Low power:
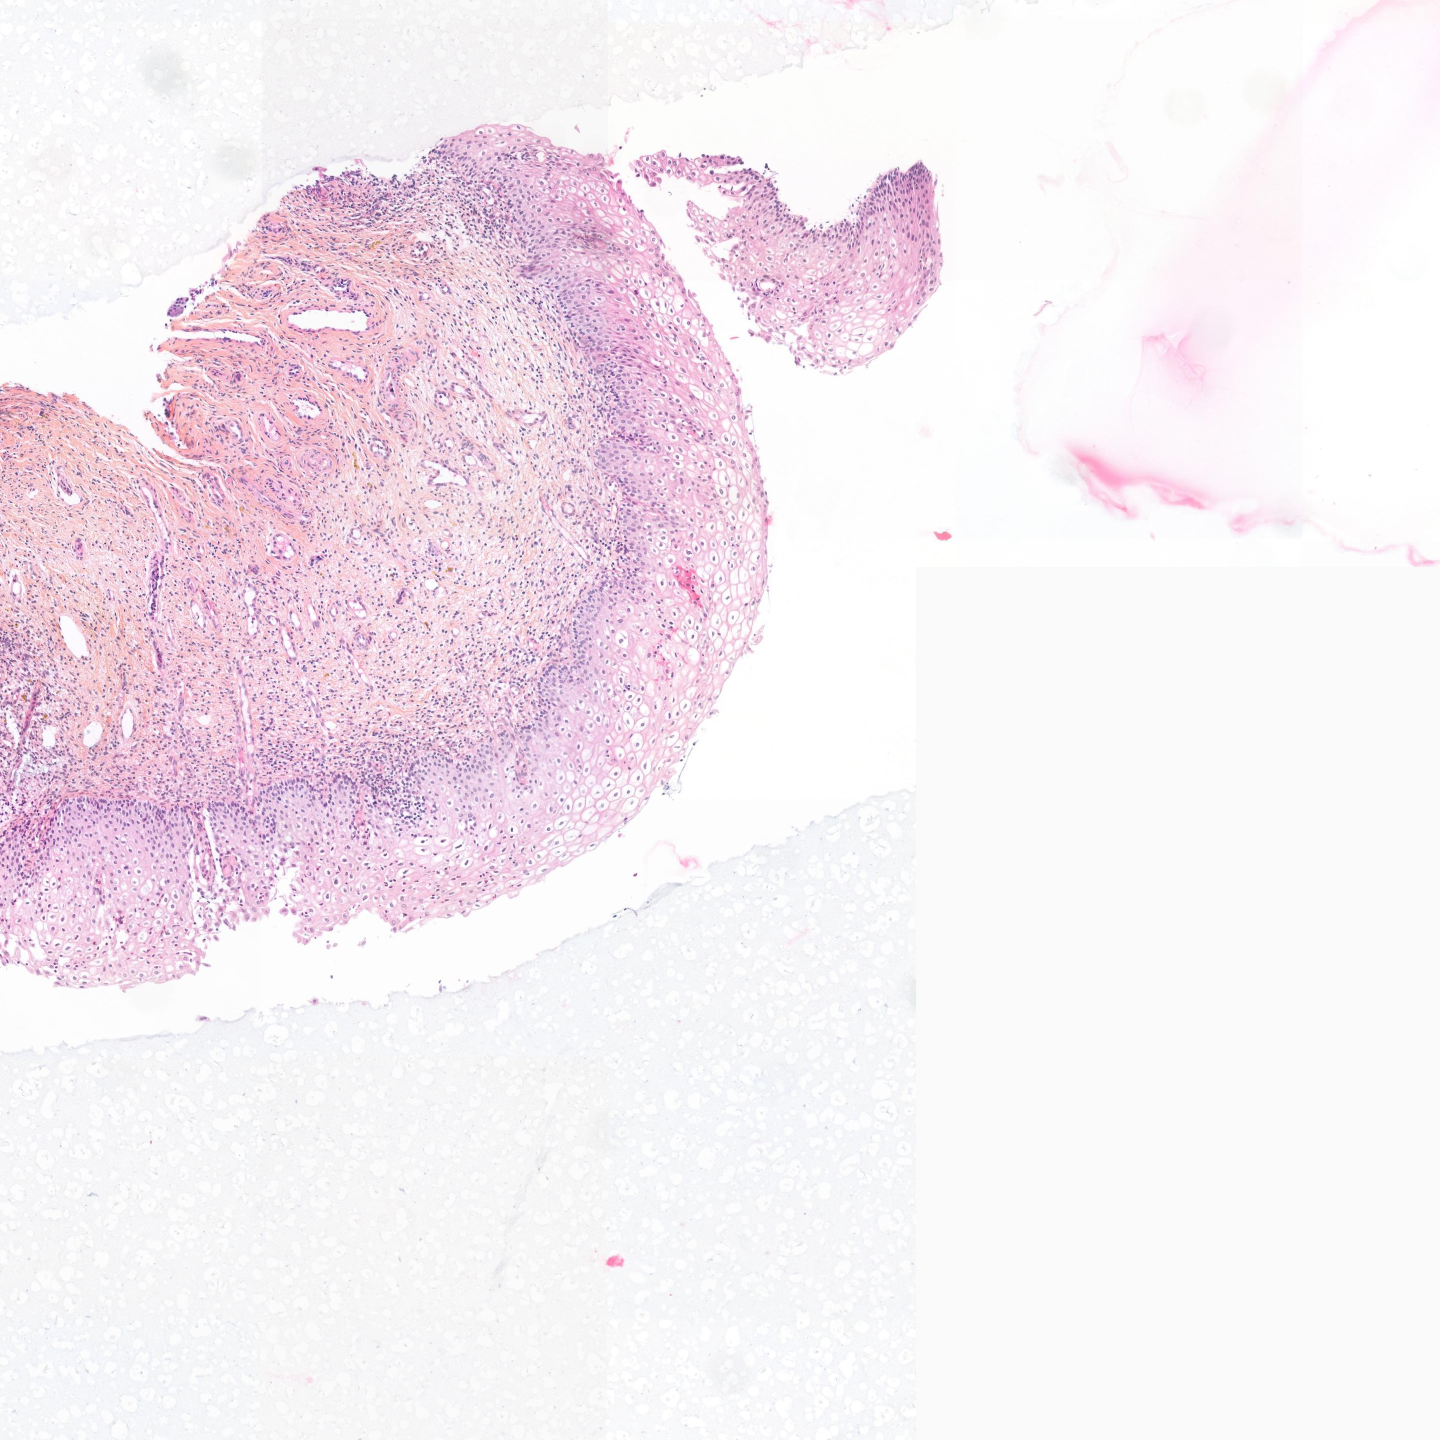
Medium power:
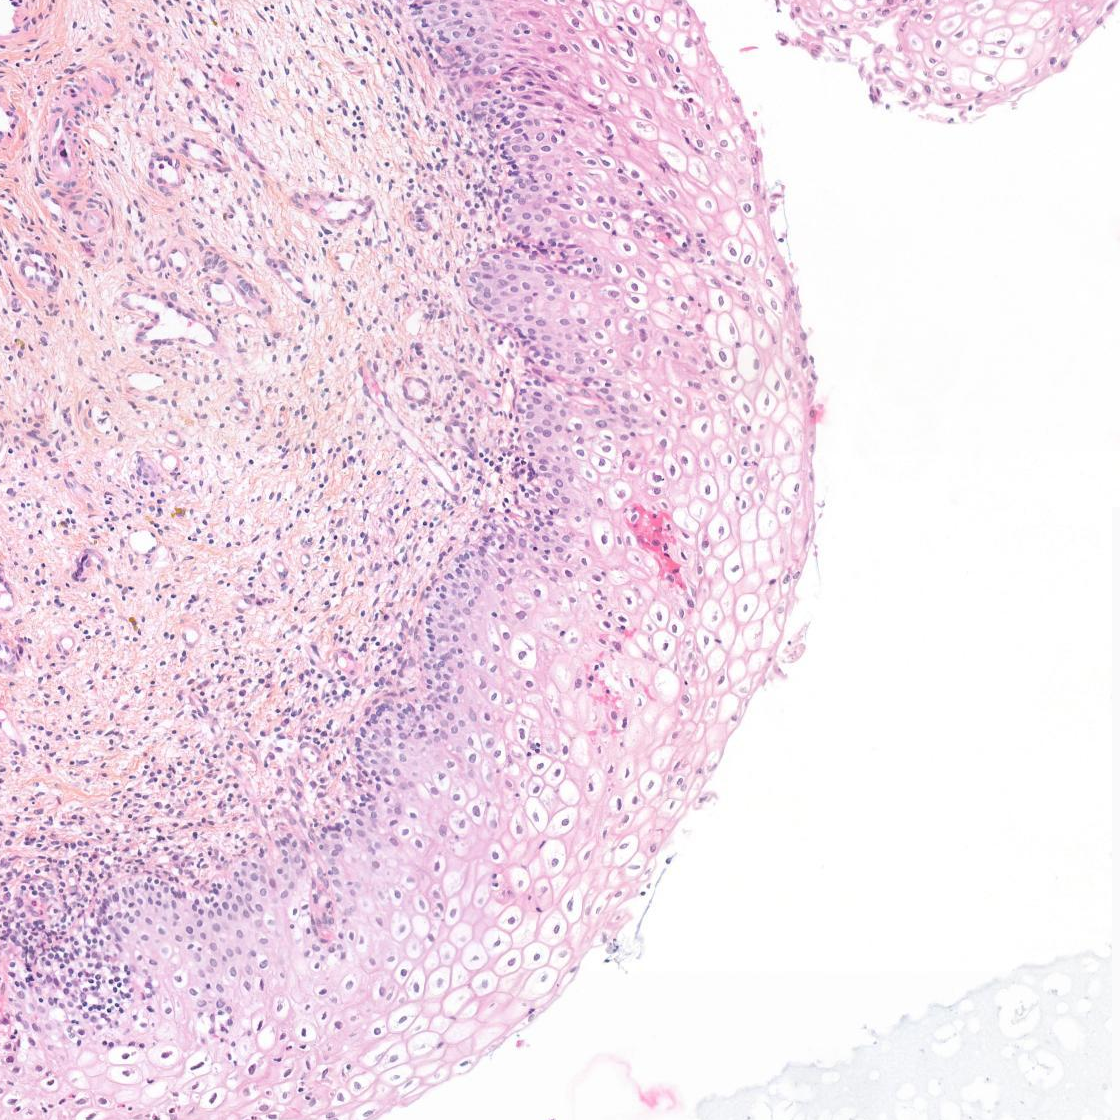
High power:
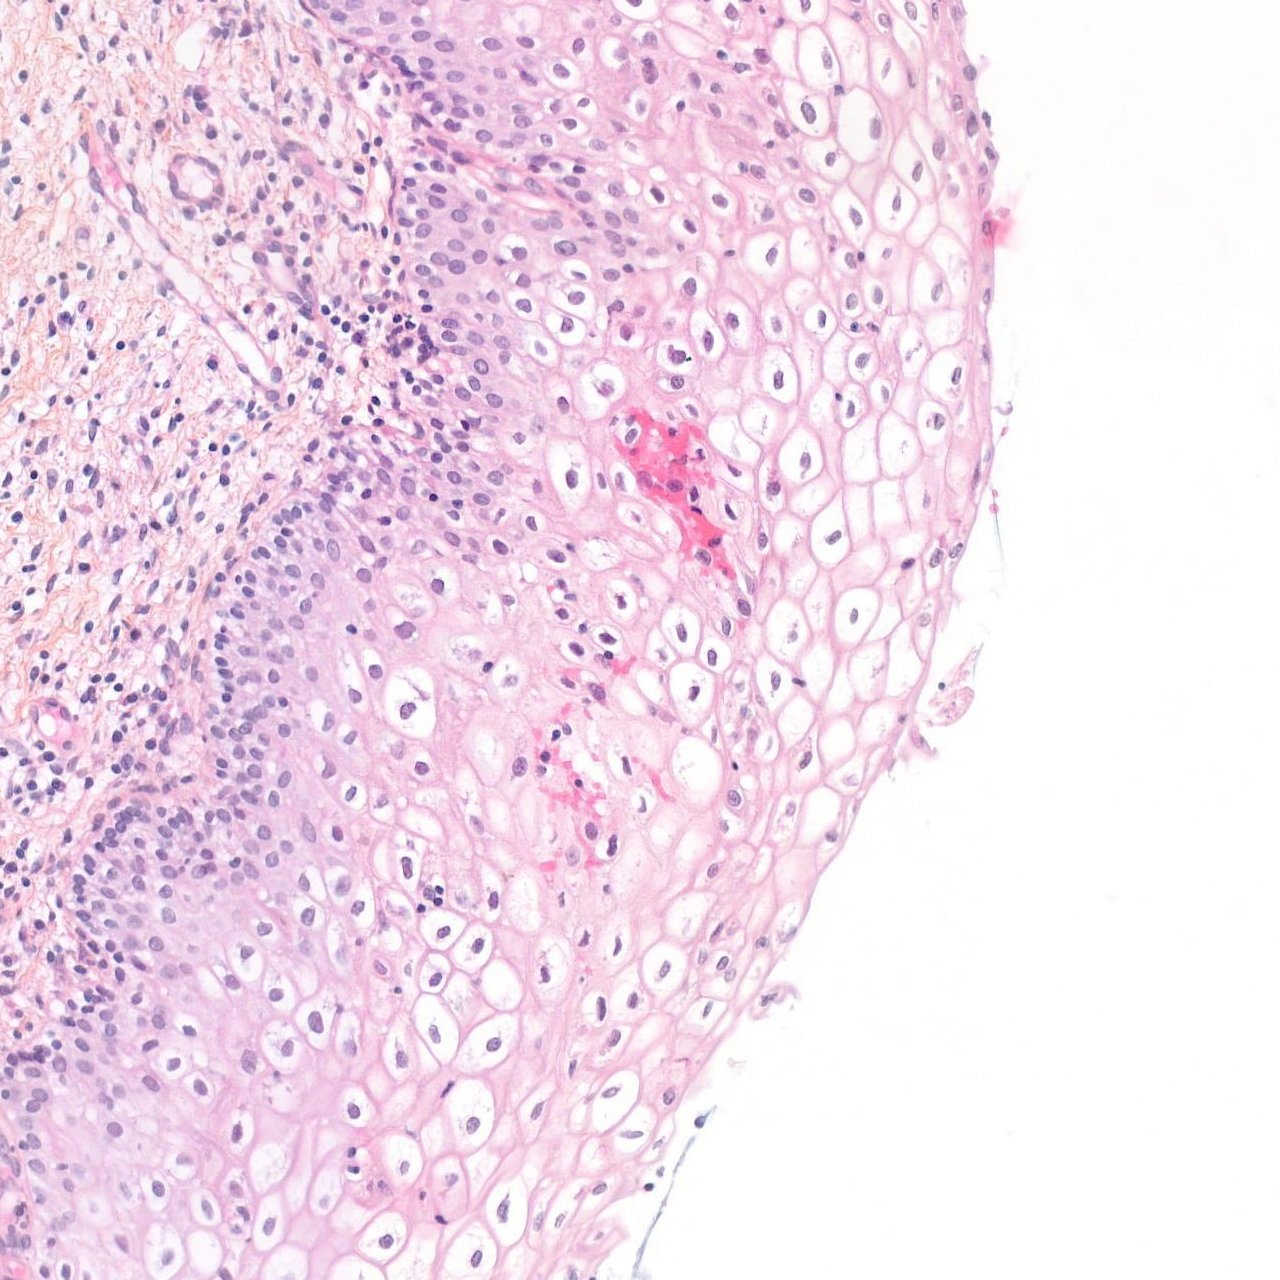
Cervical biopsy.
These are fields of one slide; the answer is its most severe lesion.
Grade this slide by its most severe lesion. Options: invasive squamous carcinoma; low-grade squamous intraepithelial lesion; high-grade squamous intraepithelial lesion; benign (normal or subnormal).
Low-grade squamous intraepithelial lesion.